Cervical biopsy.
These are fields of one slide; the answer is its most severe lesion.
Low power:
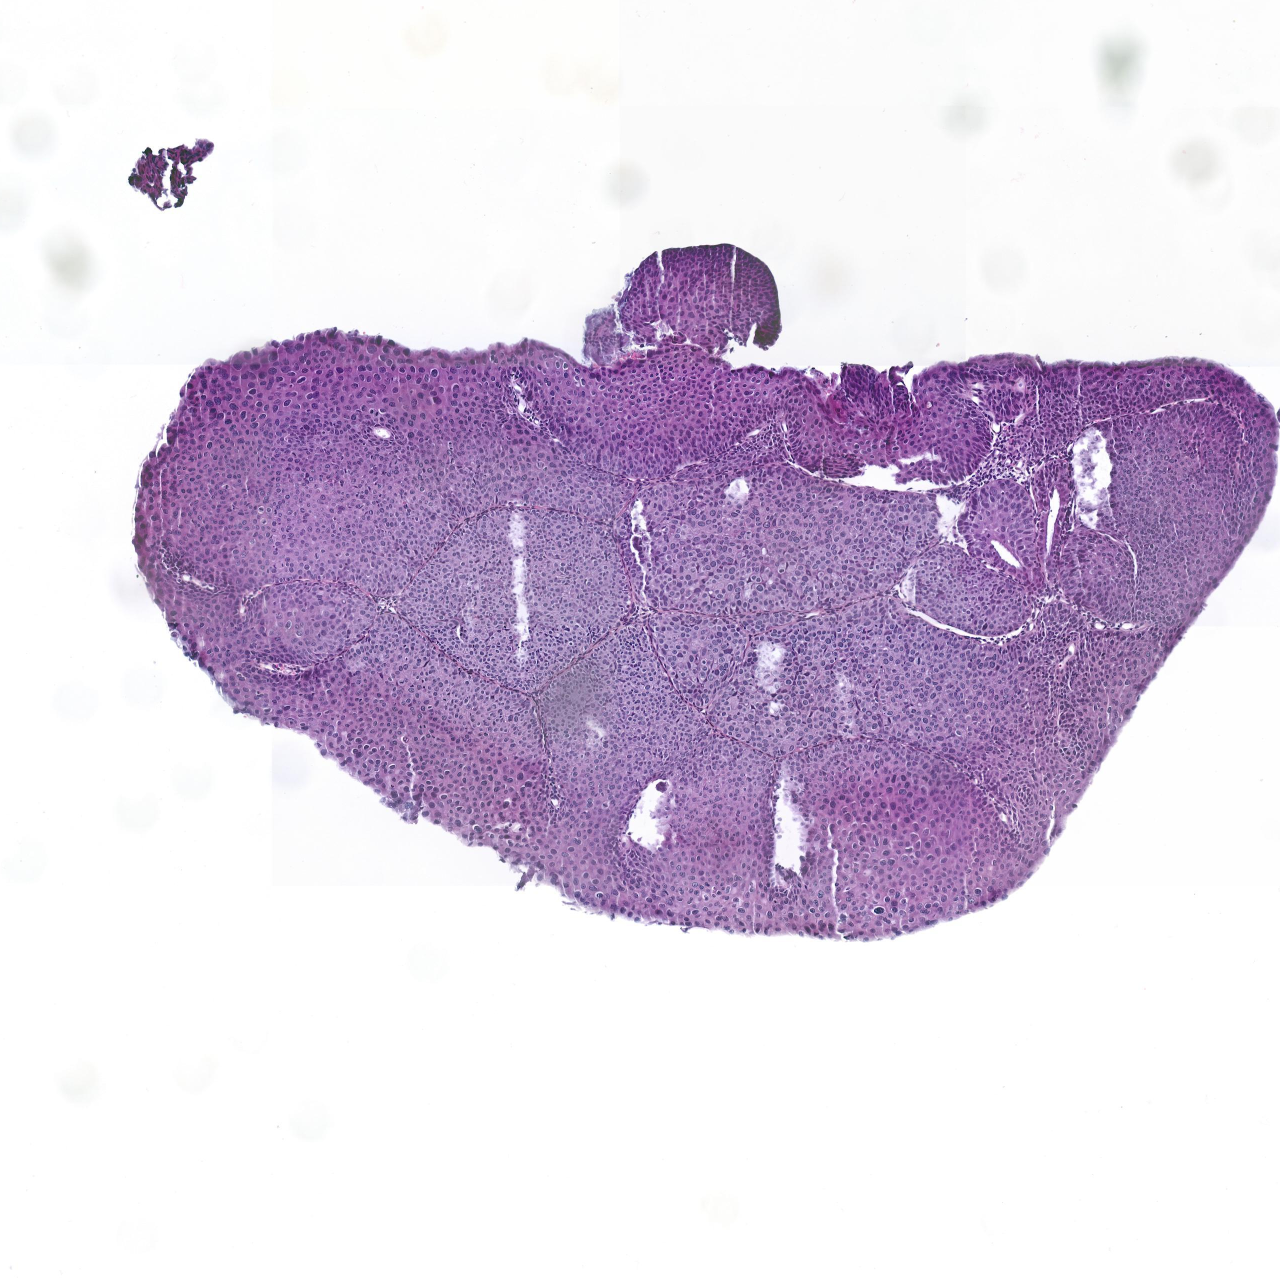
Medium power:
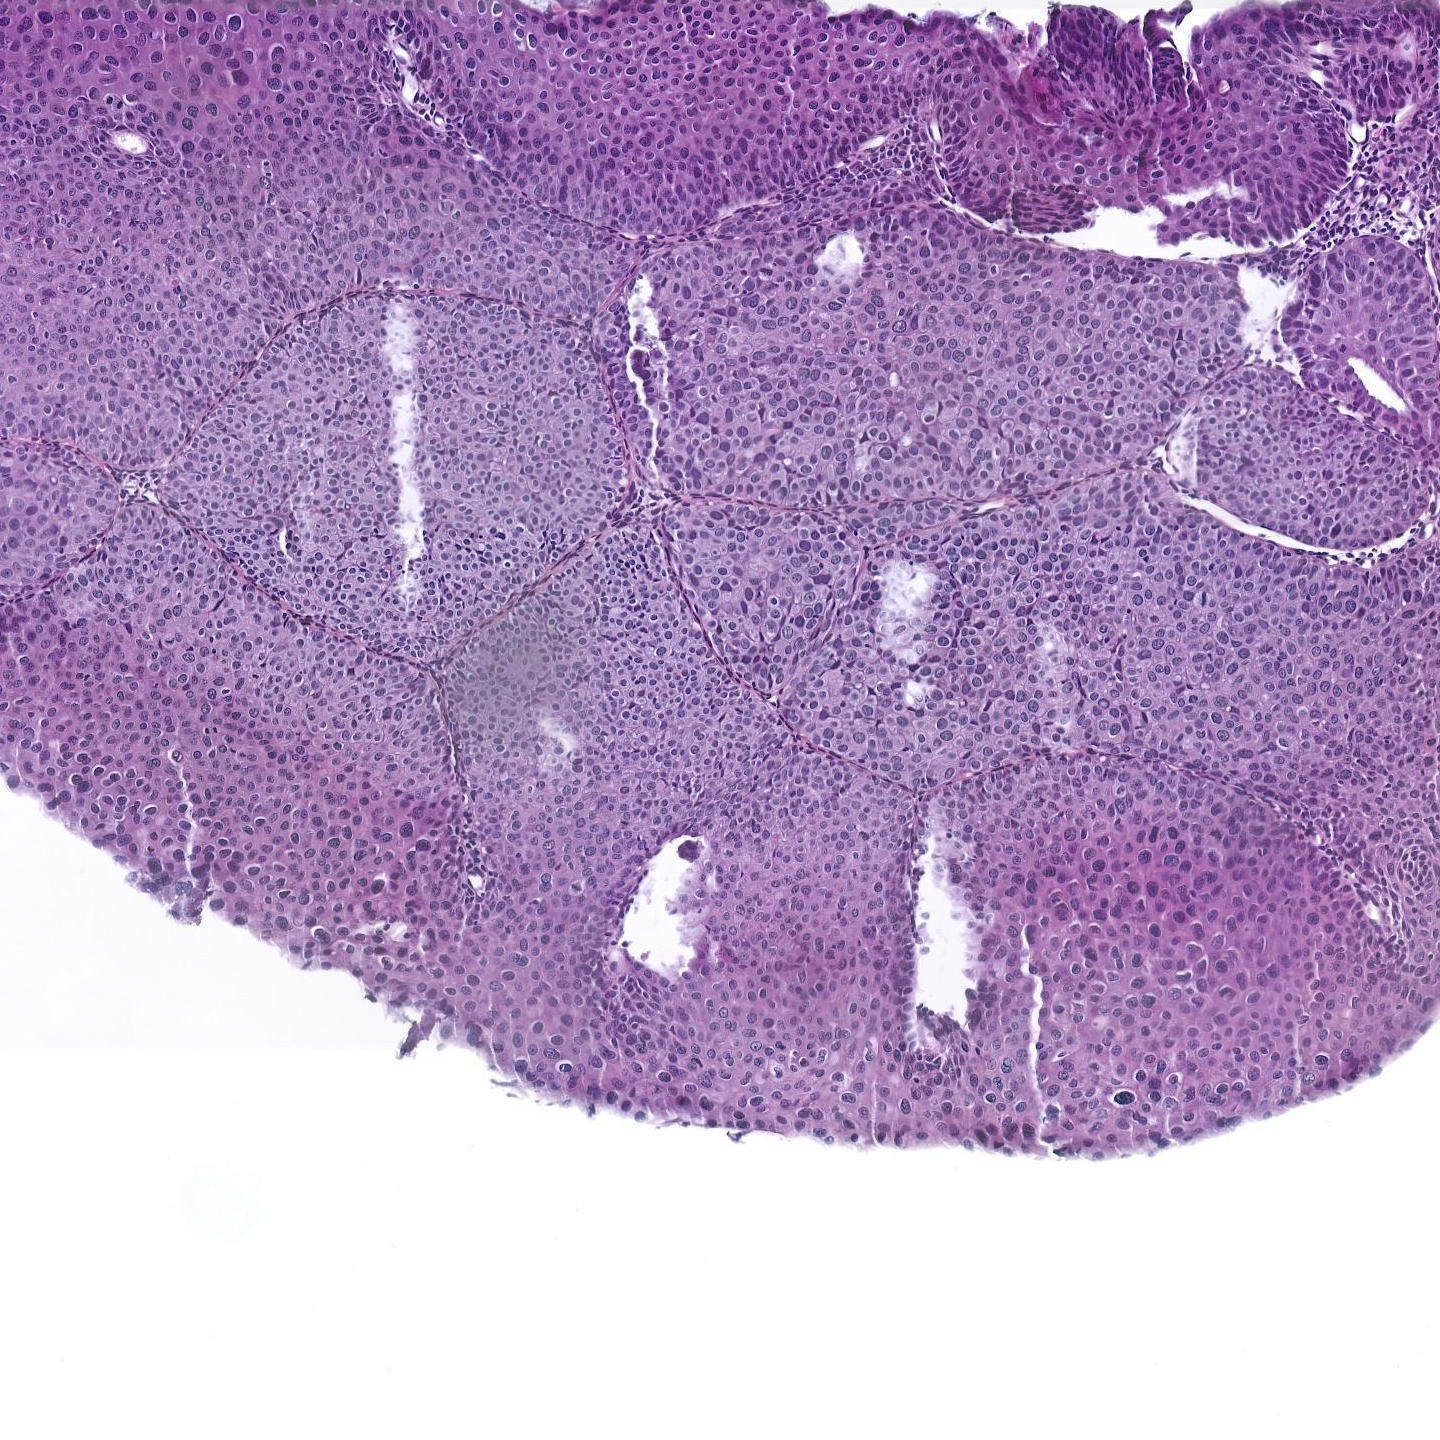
High-grade squamous intraepithelial lesion.